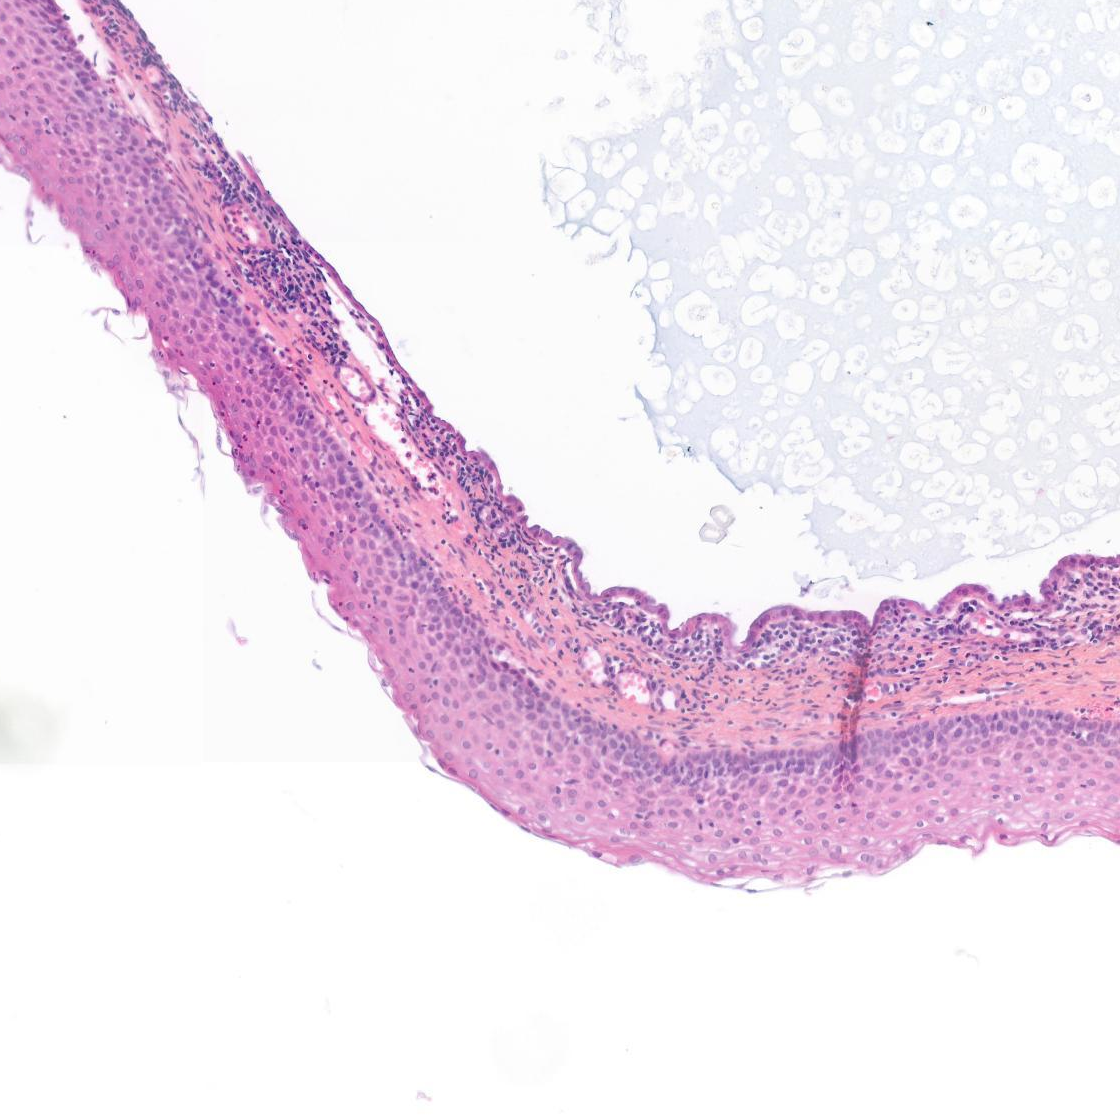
Cervical biopsy.
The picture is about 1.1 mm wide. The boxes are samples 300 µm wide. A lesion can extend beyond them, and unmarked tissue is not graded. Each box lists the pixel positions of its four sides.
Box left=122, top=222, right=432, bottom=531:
Benign (normal or subnormal).
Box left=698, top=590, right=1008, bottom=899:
Benign (normal or subnormal).